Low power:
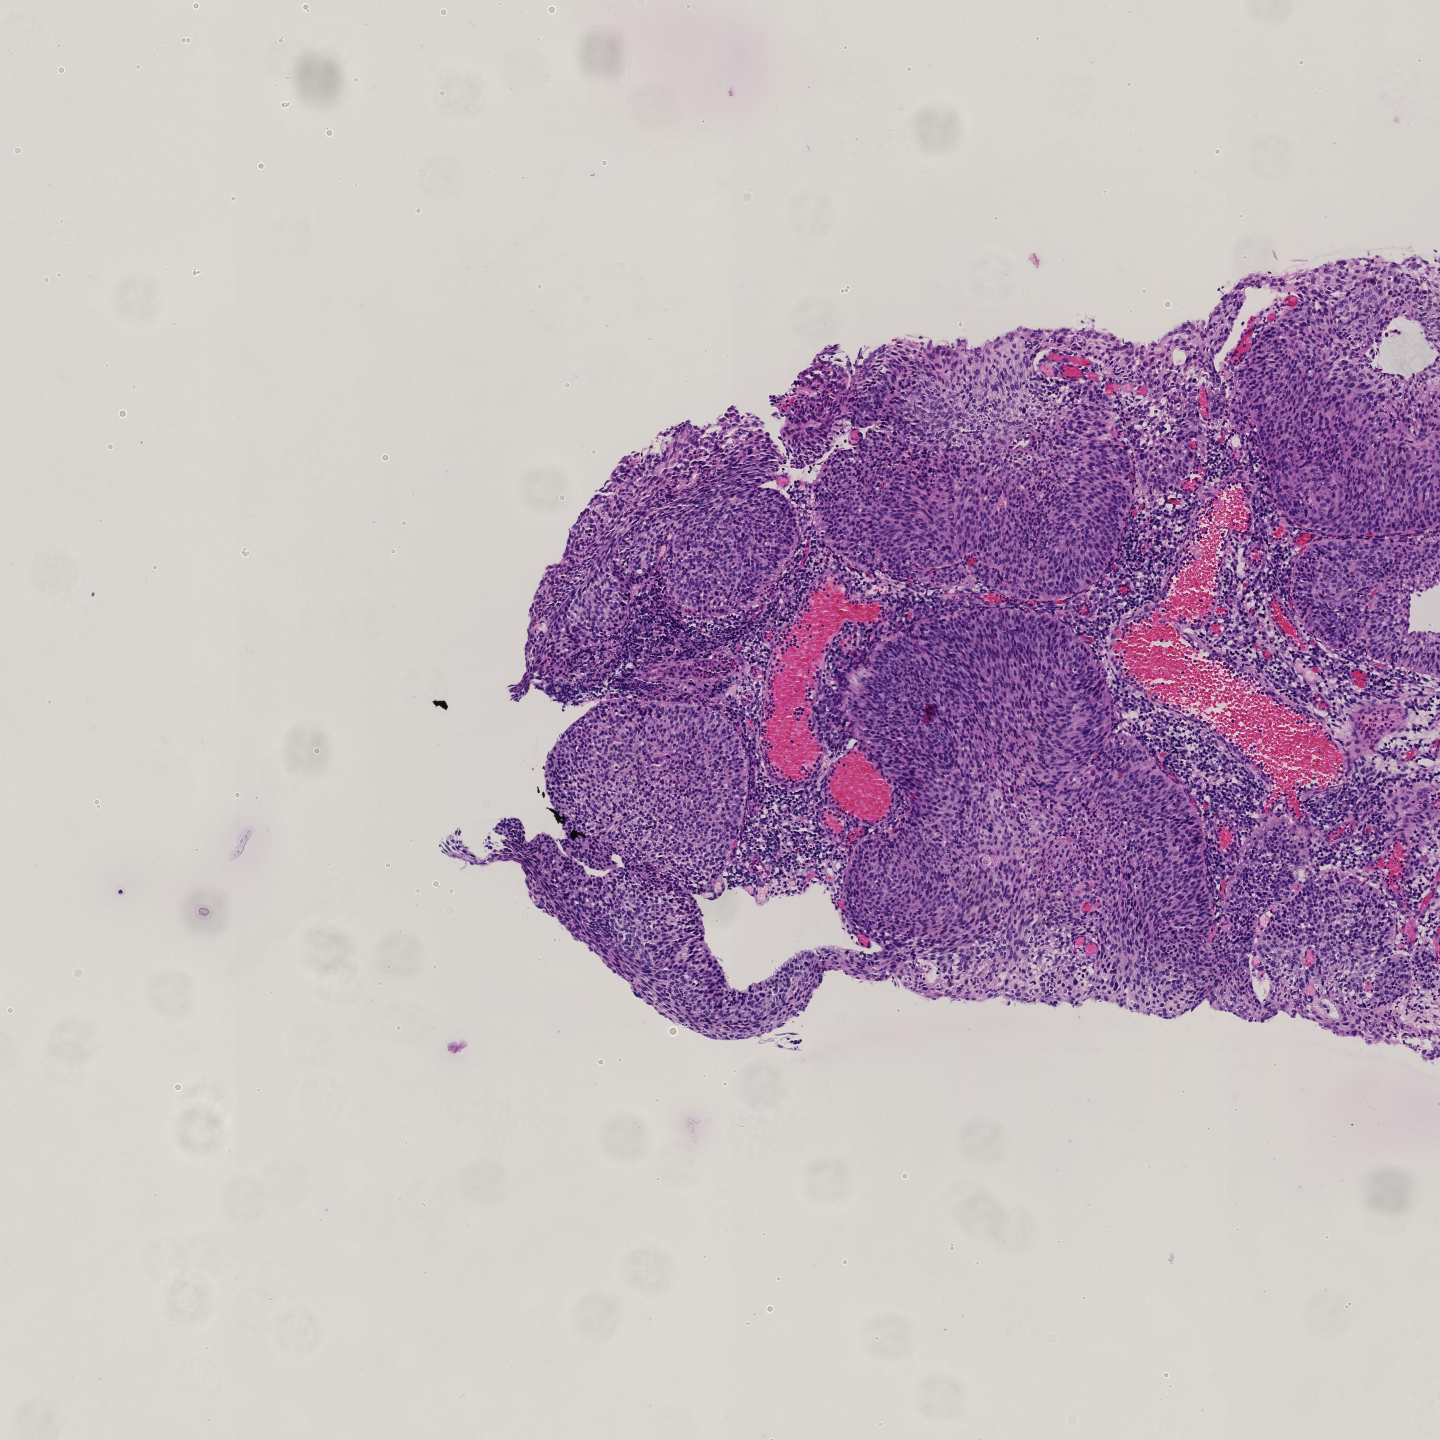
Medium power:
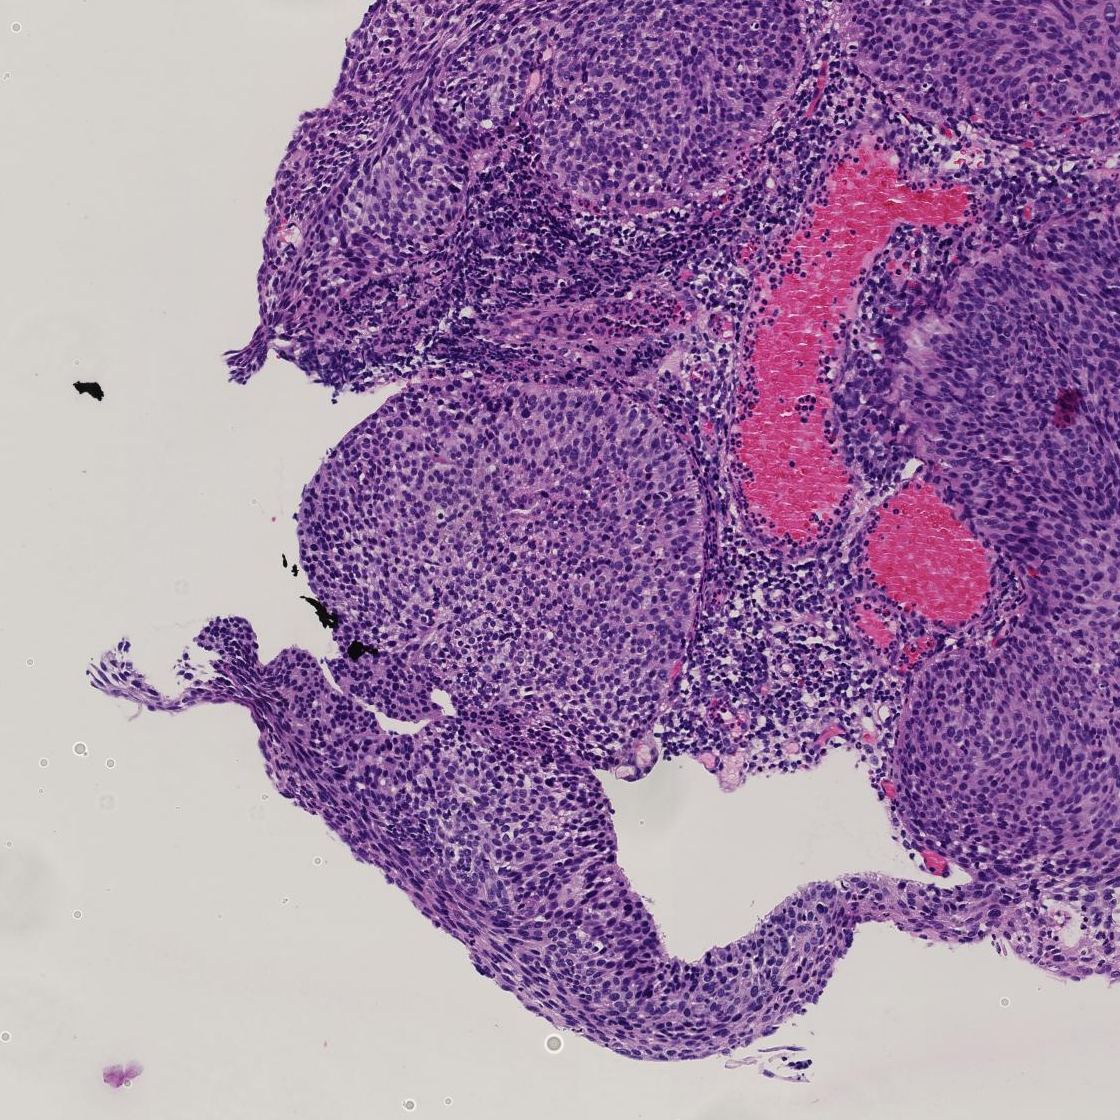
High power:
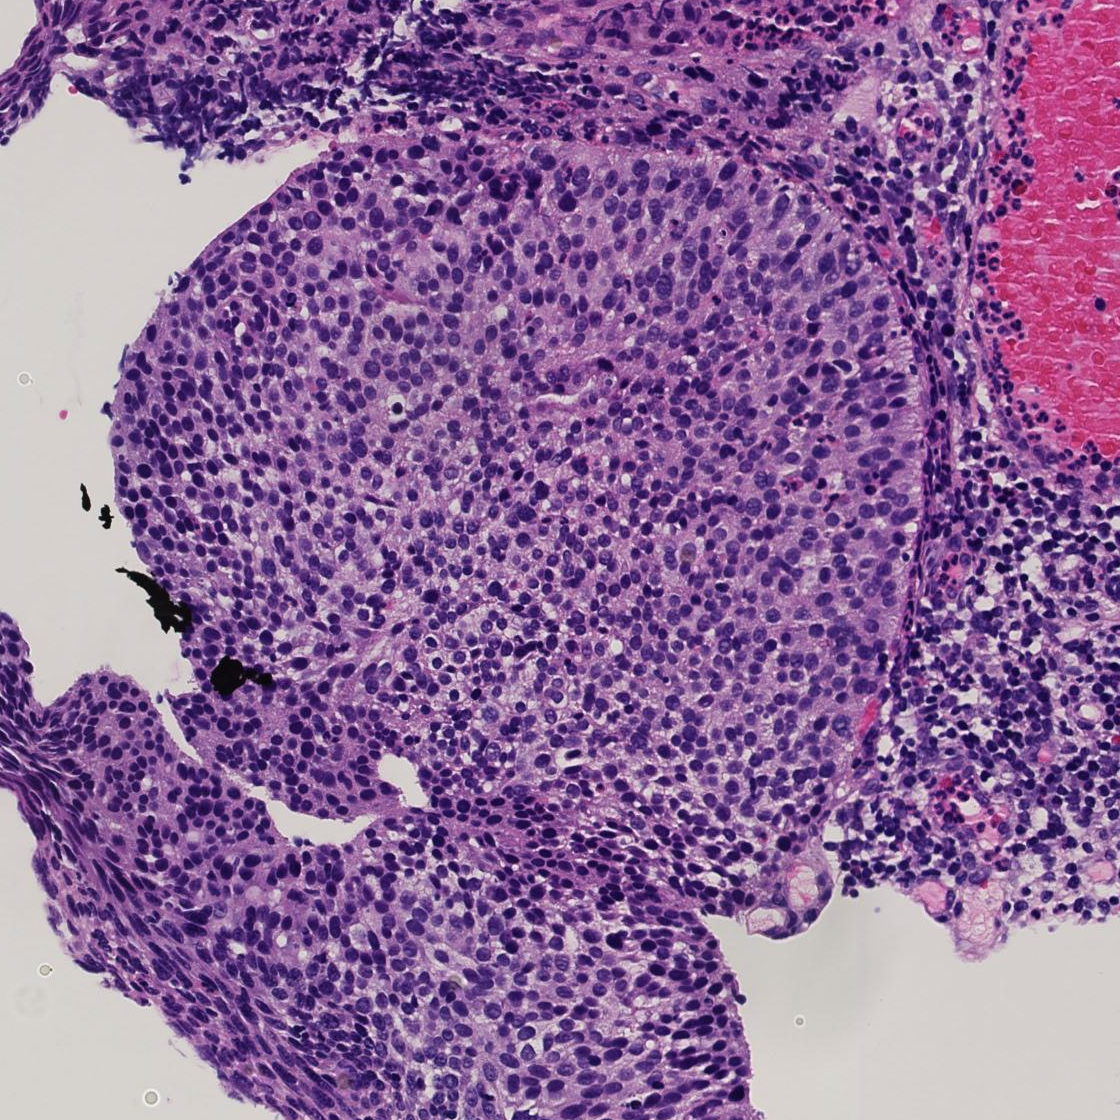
Biopsy of the uterine cervix.
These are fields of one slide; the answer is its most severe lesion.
Most severe finding on the slide: high-grade squamous intraepithelial lesion.